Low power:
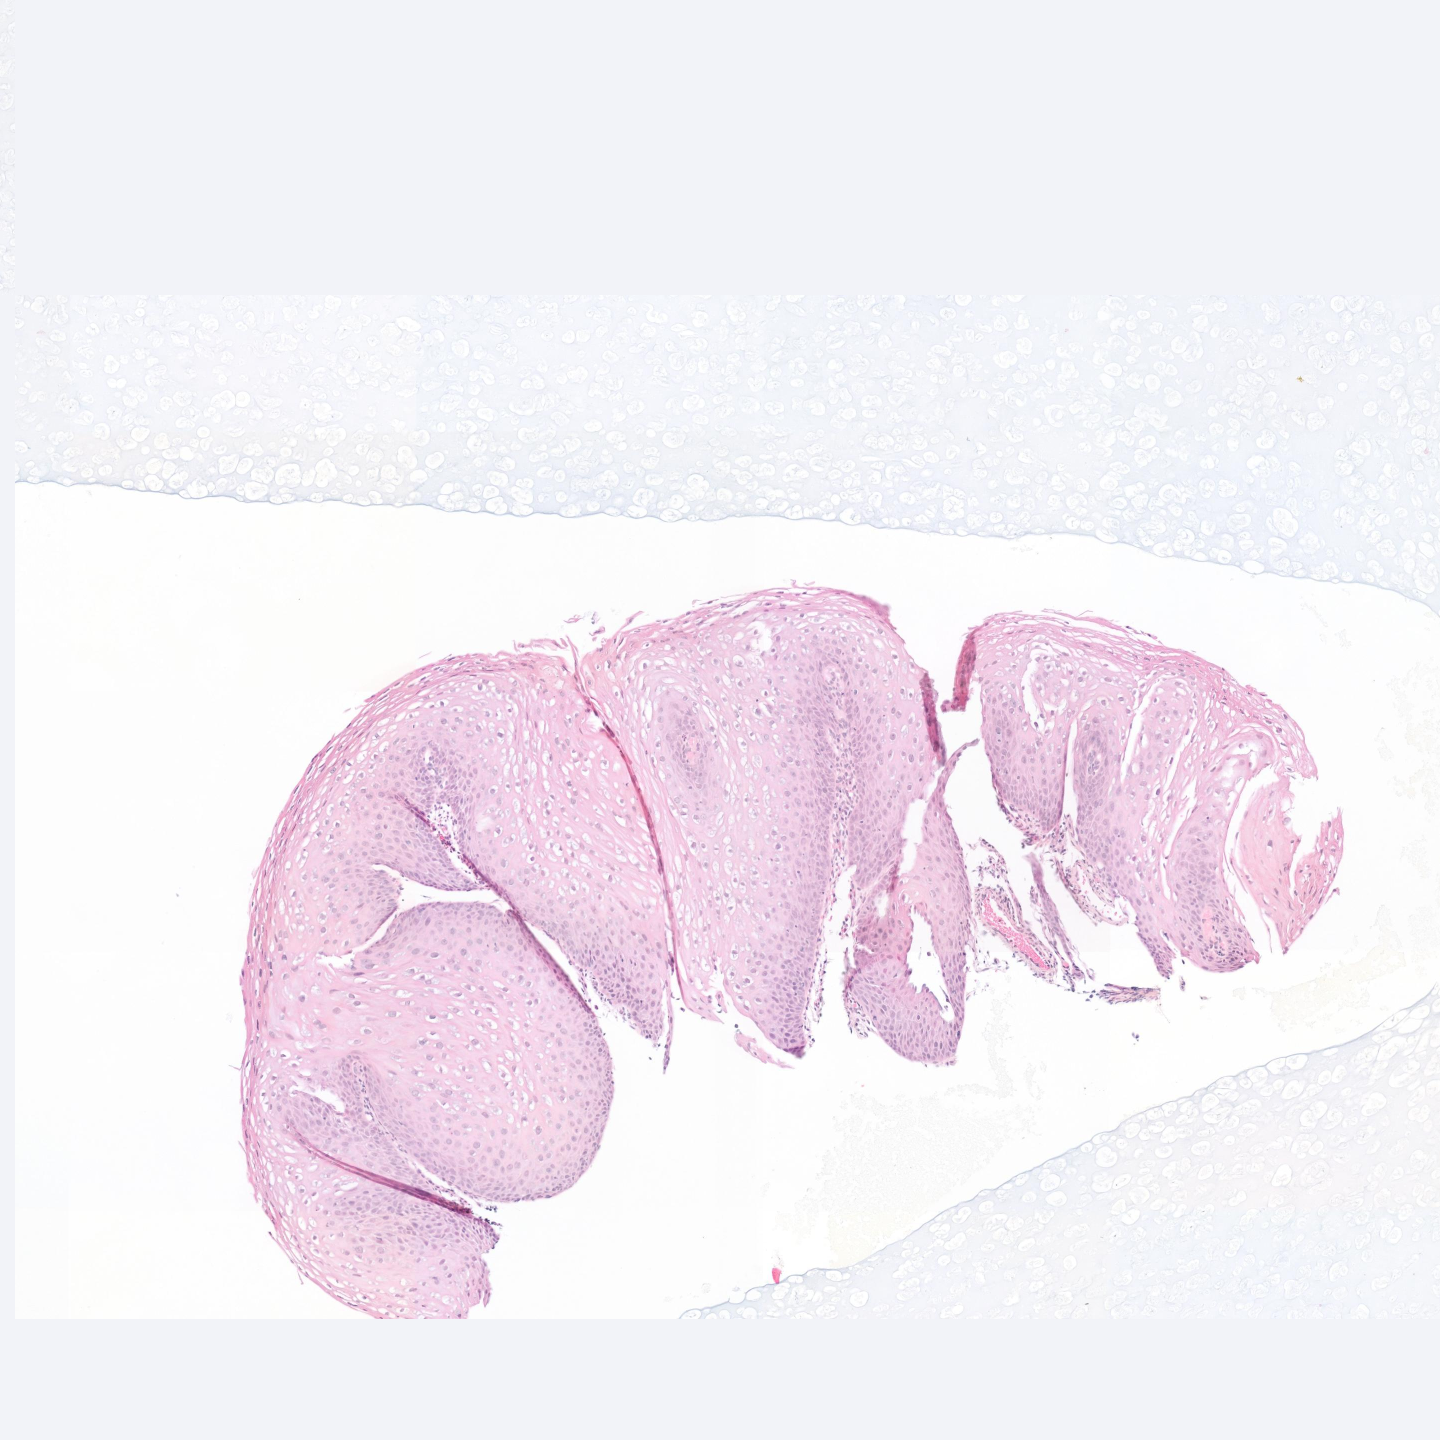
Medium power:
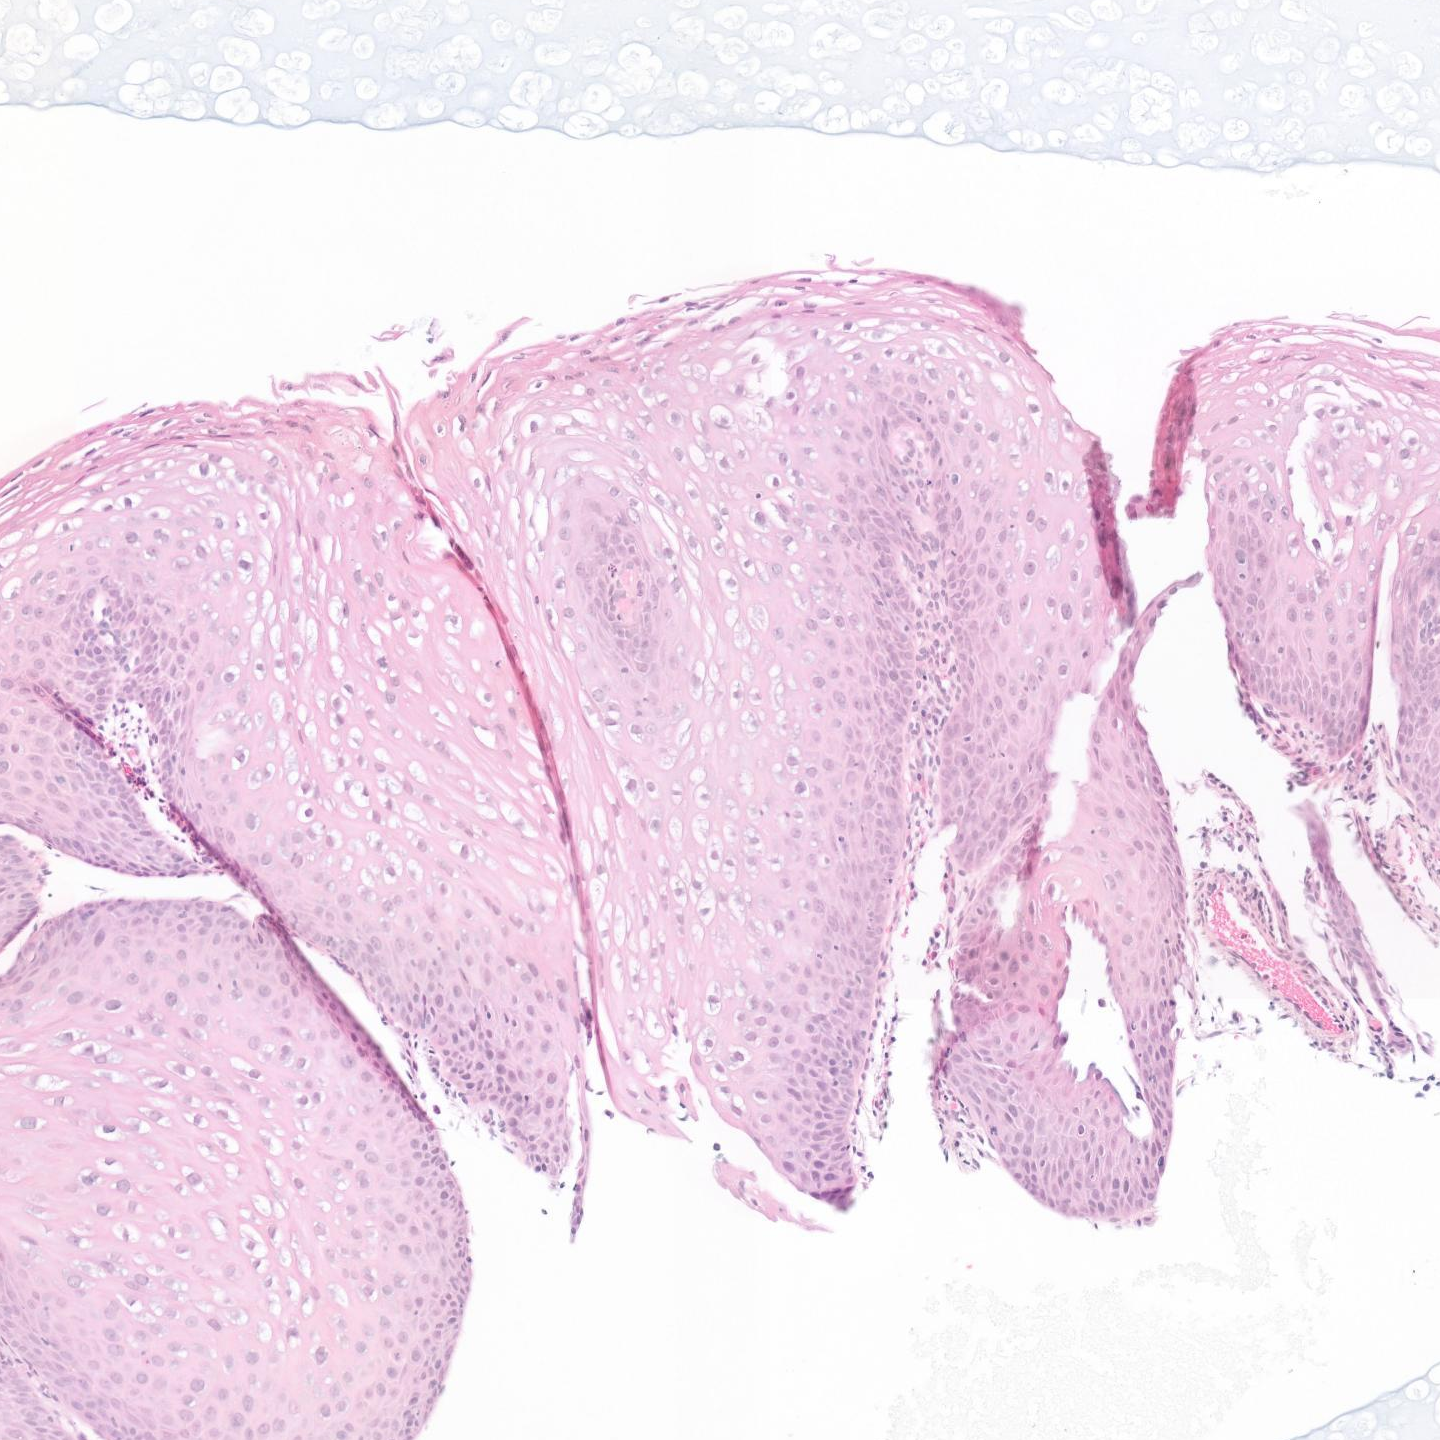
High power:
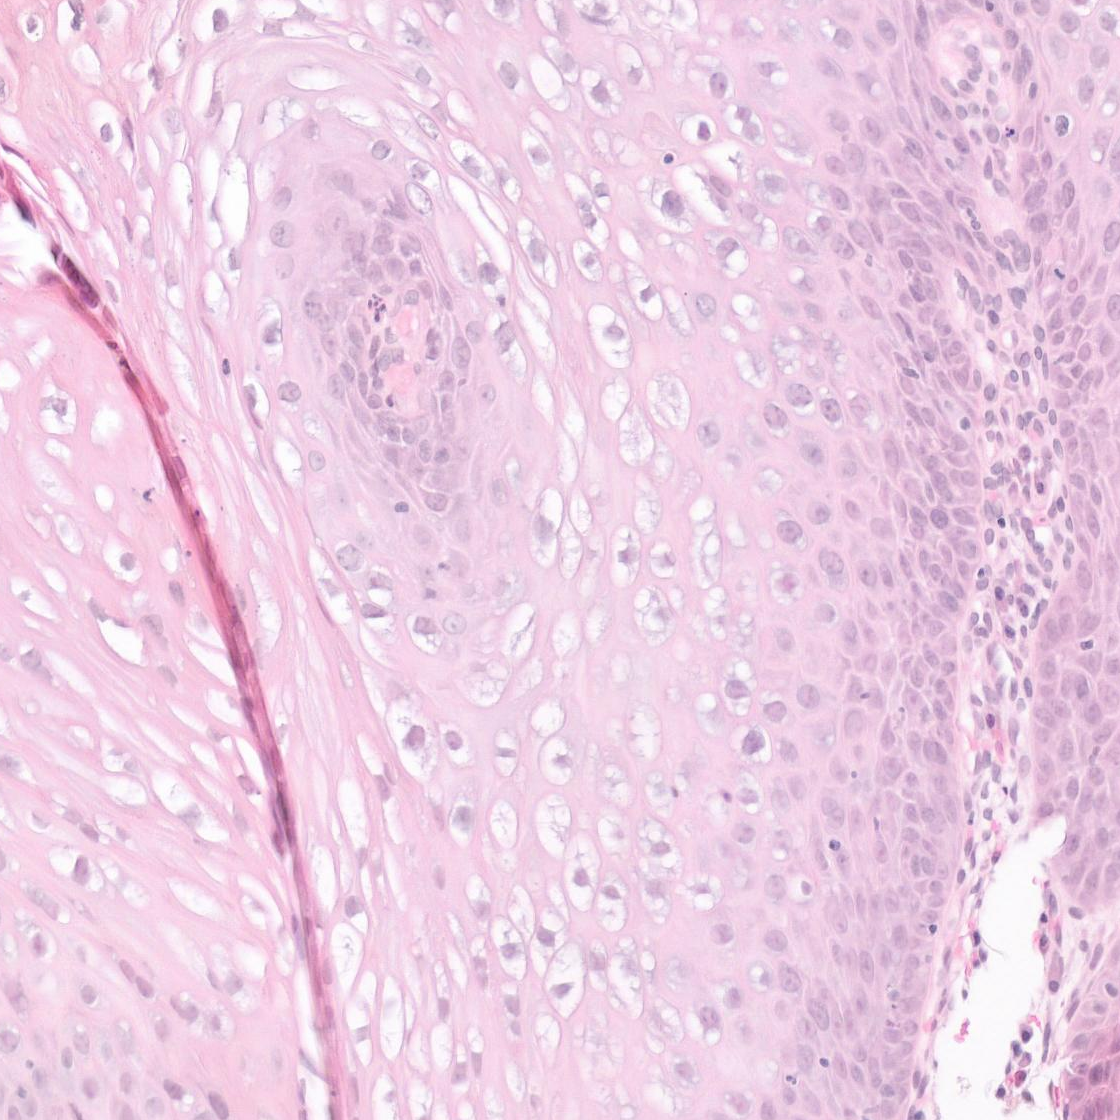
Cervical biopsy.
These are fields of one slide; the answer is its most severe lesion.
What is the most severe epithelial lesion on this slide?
Slide grade: LSIL (low-grade squamous intraepithelial lesion).